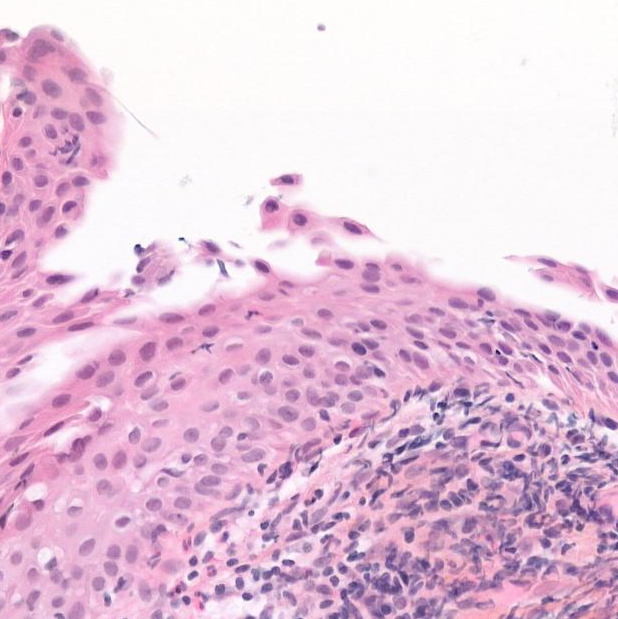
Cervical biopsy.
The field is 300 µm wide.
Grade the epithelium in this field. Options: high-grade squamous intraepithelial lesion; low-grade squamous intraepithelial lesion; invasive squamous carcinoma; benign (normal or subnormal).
Low-grade squamous intraepithelial lesion.